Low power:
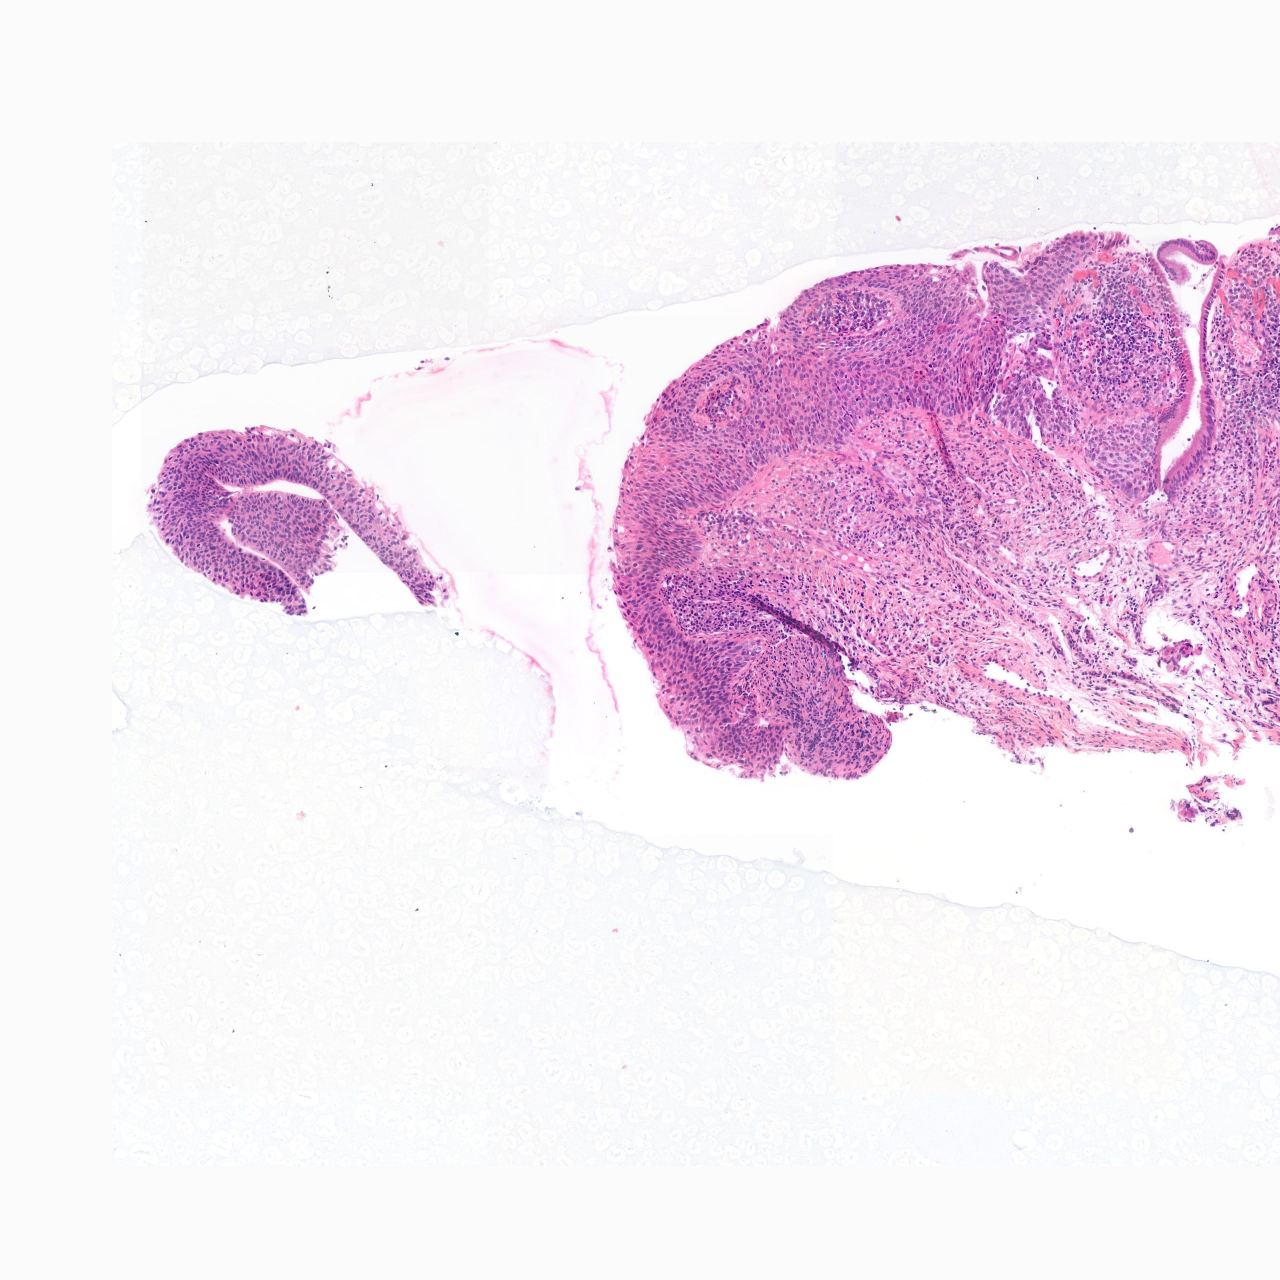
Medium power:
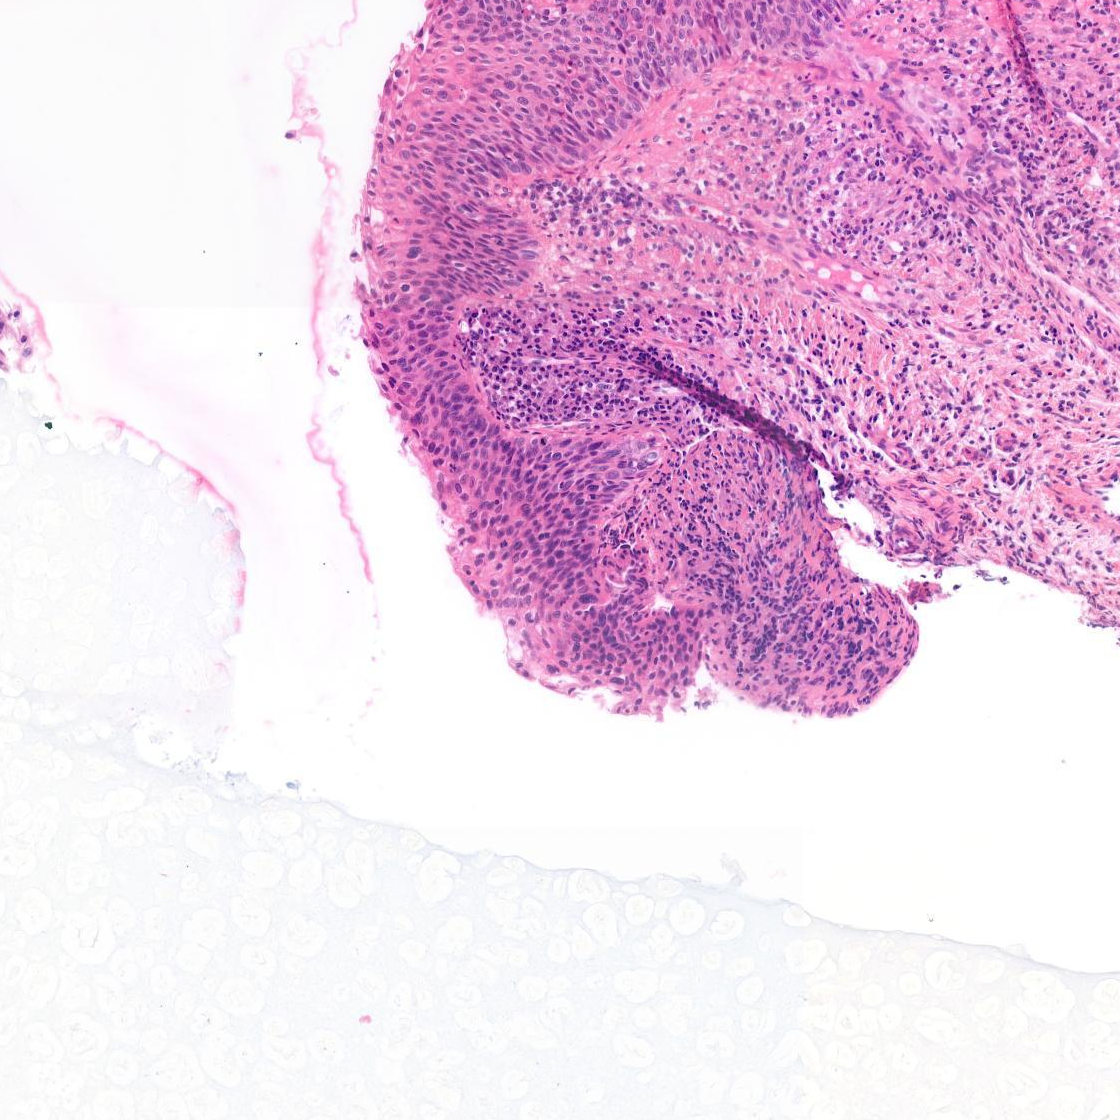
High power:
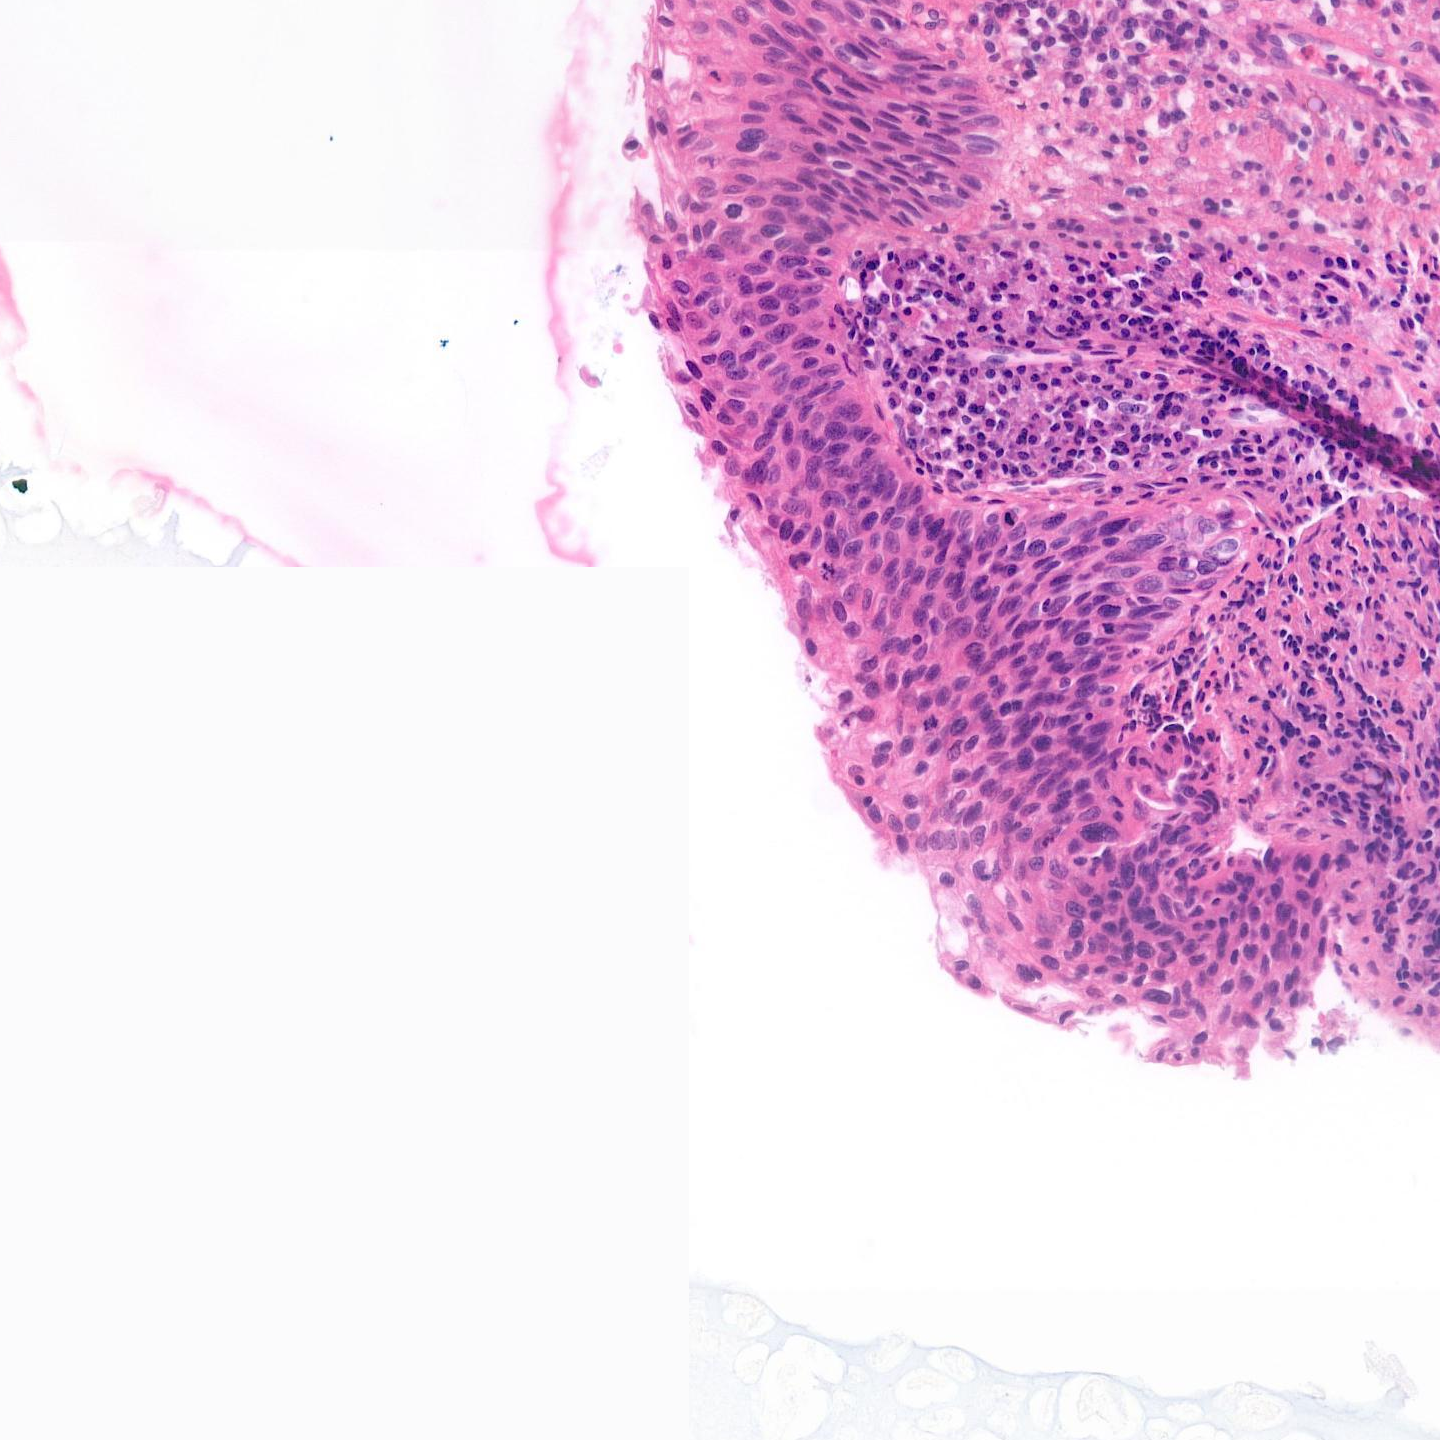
Biopsy of the uterine cervix.
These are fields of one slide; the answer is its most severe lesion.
HSIL (high-grade squamous intraepithelial lesion).